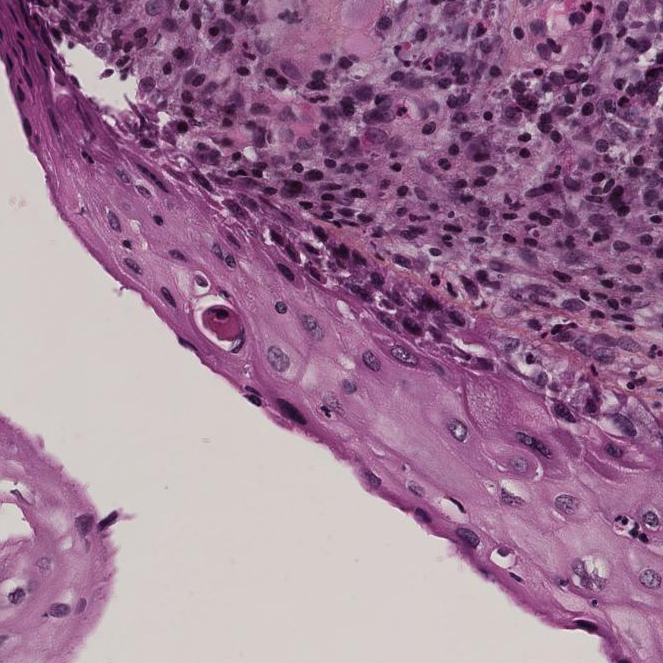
Biopsy of the uterine cervix.
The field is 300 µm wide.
Low-grade squamous intraepithelial lesion.